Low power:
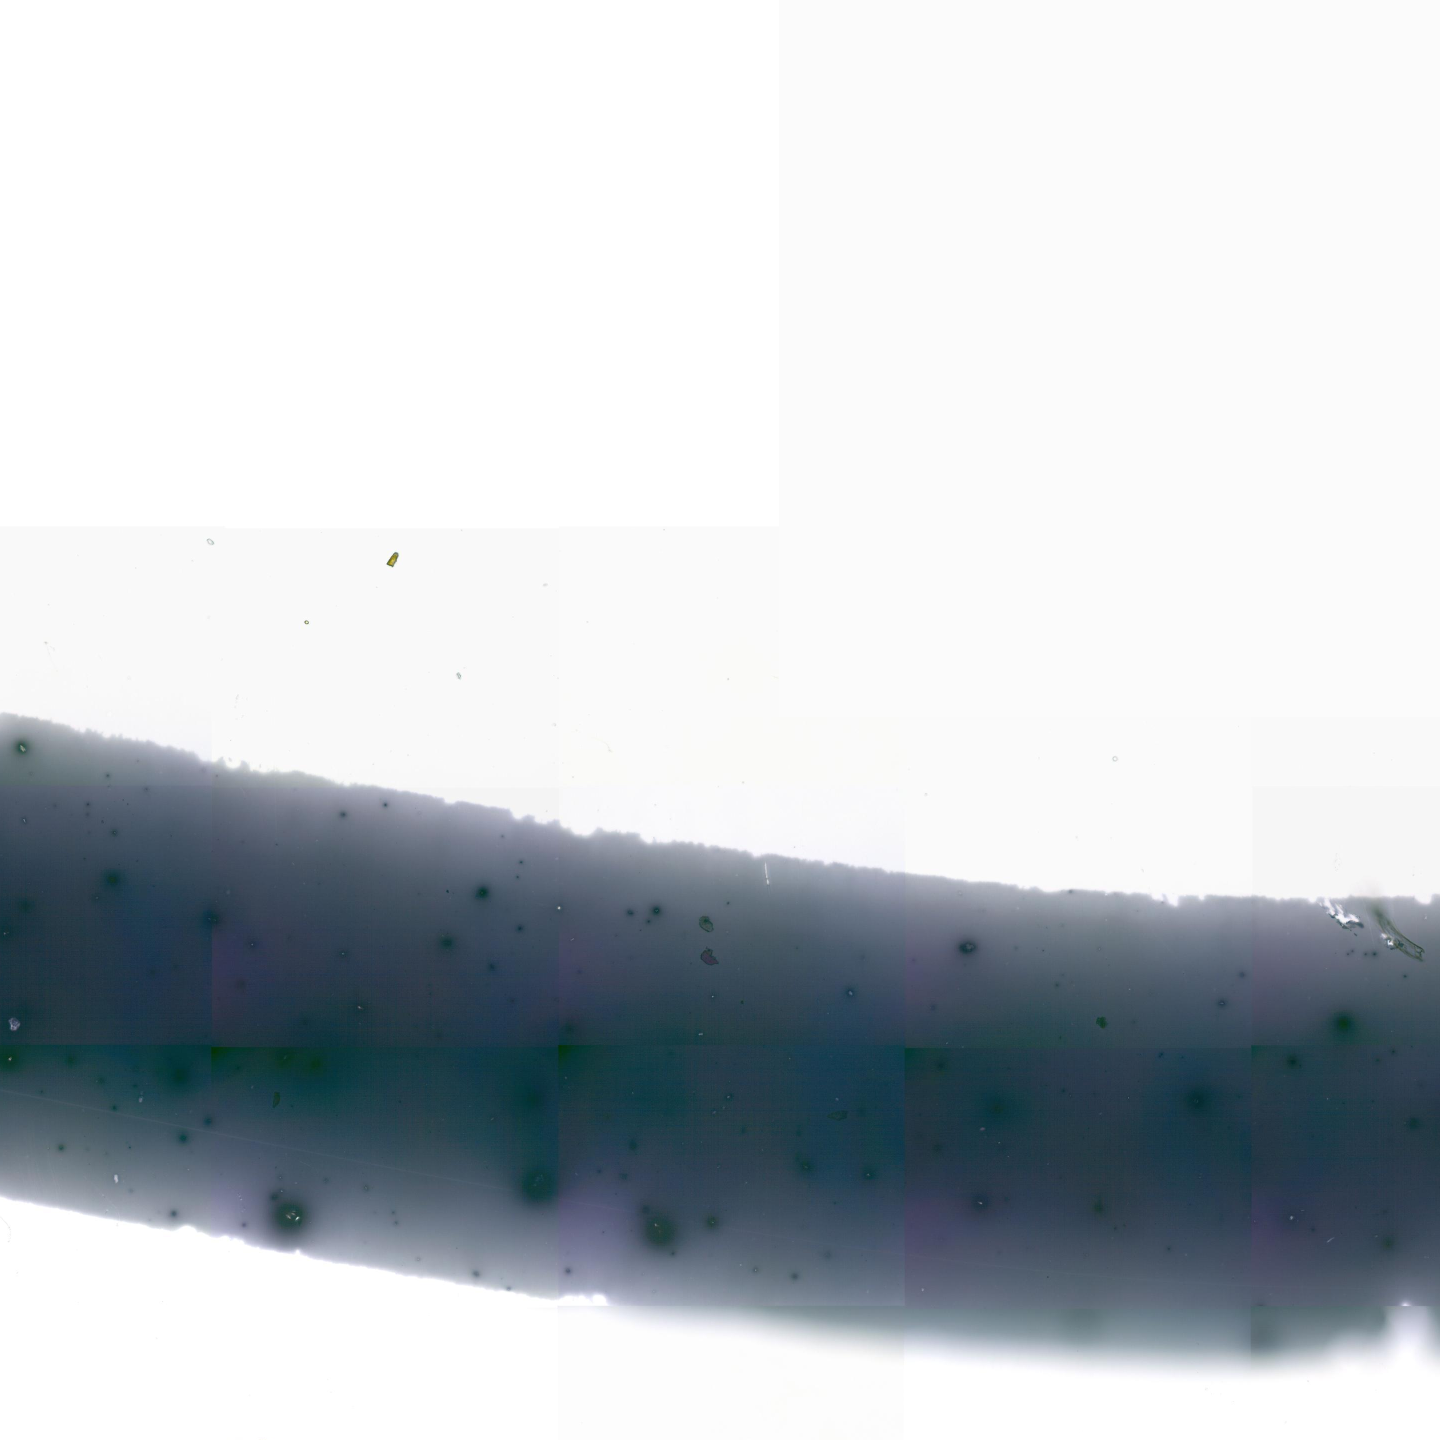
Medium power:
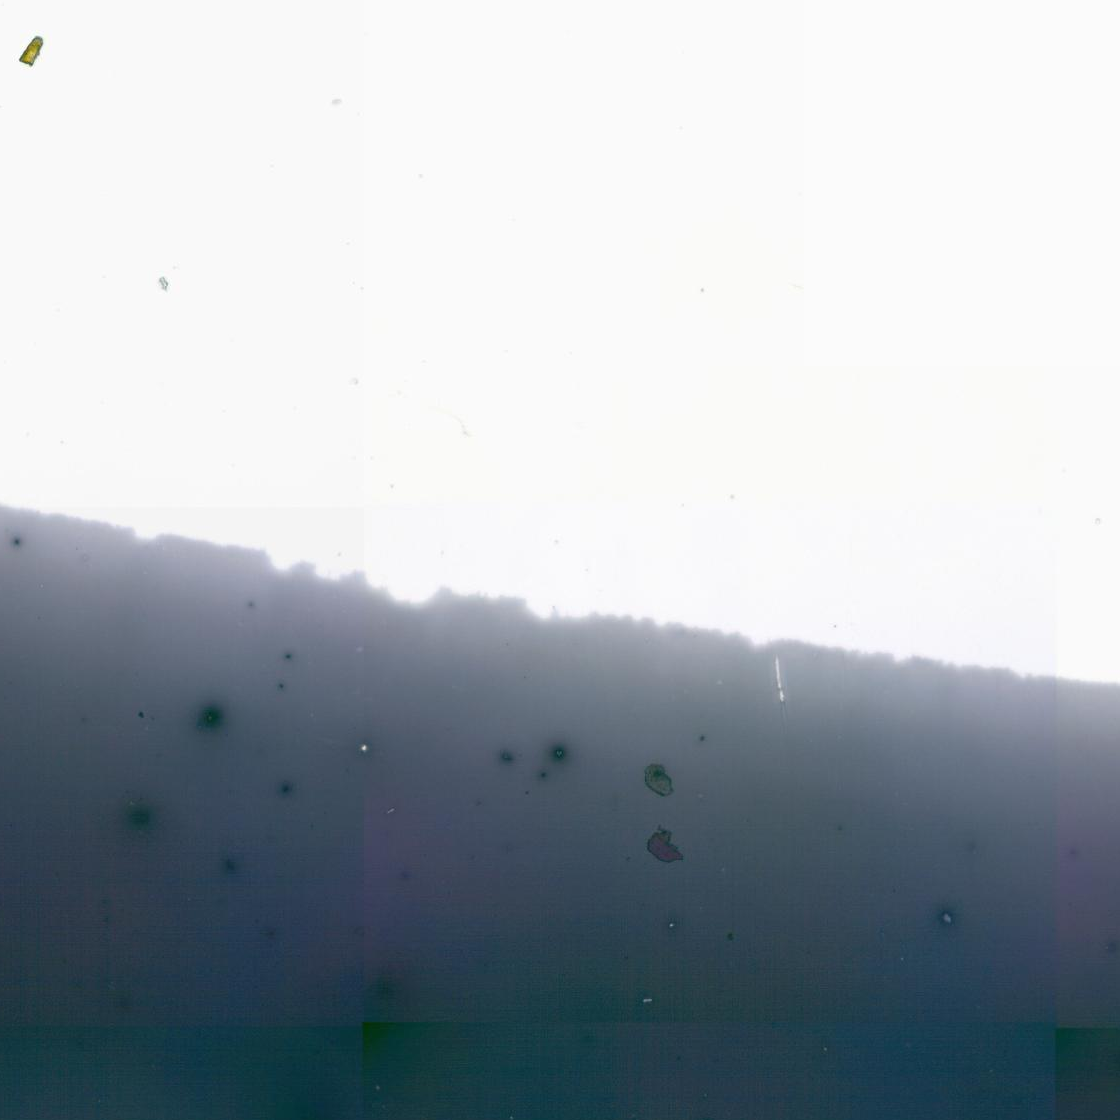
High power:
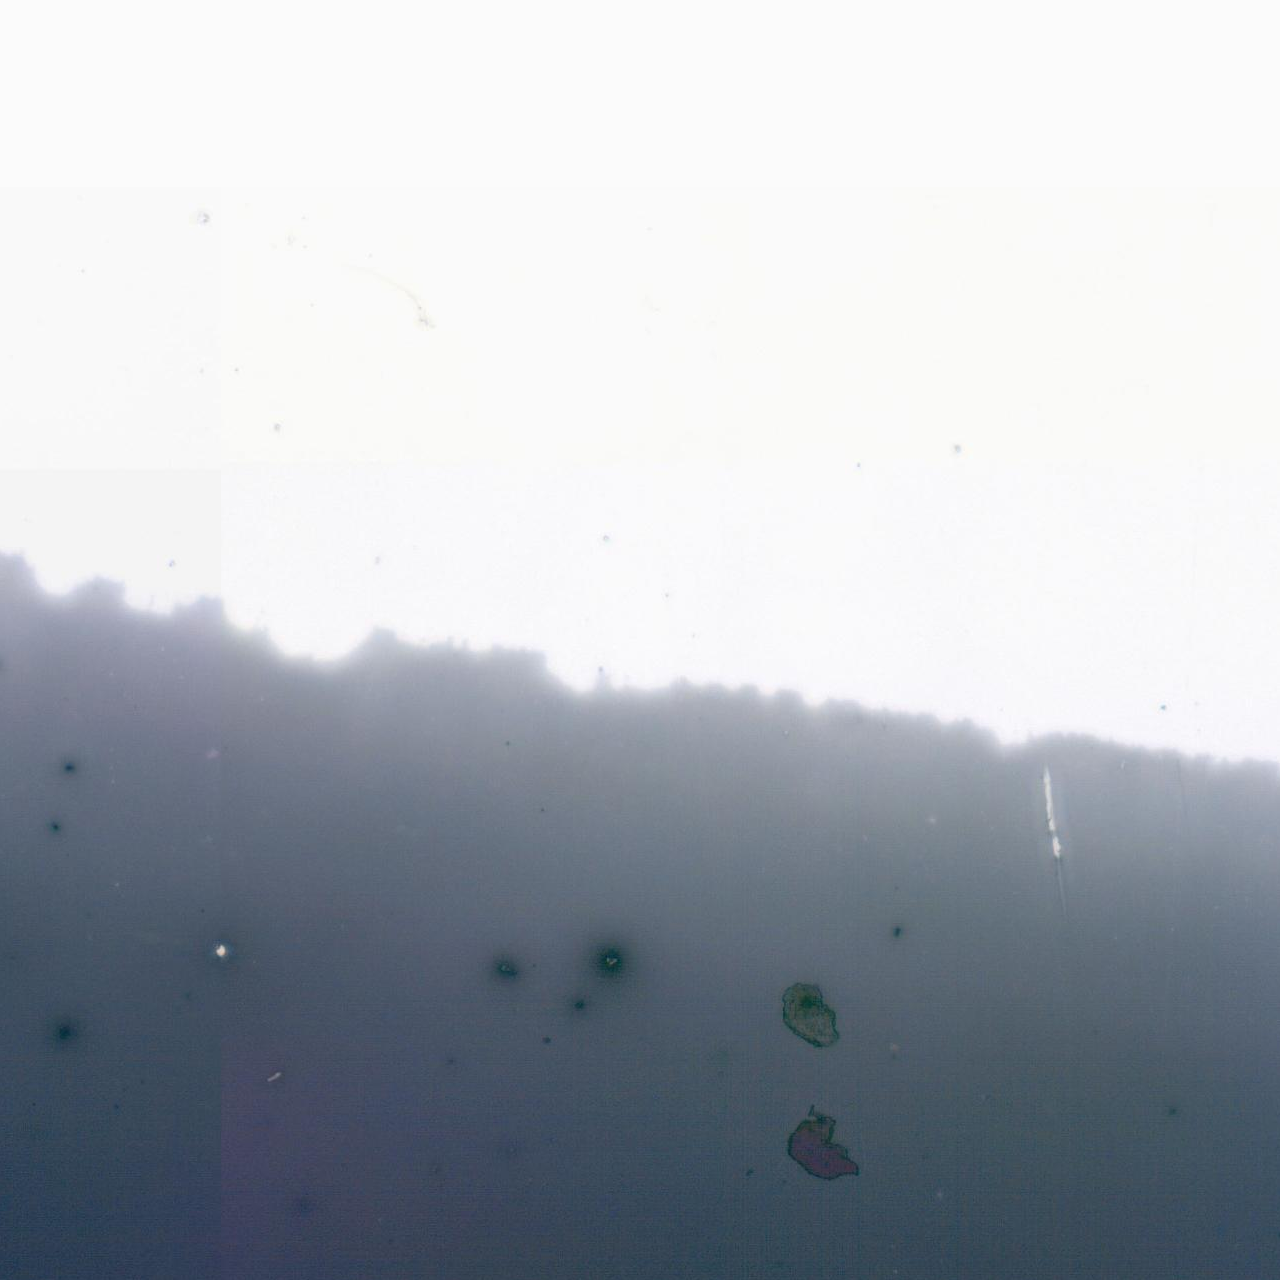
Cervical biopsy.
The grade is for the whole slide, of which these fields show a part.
Benign.